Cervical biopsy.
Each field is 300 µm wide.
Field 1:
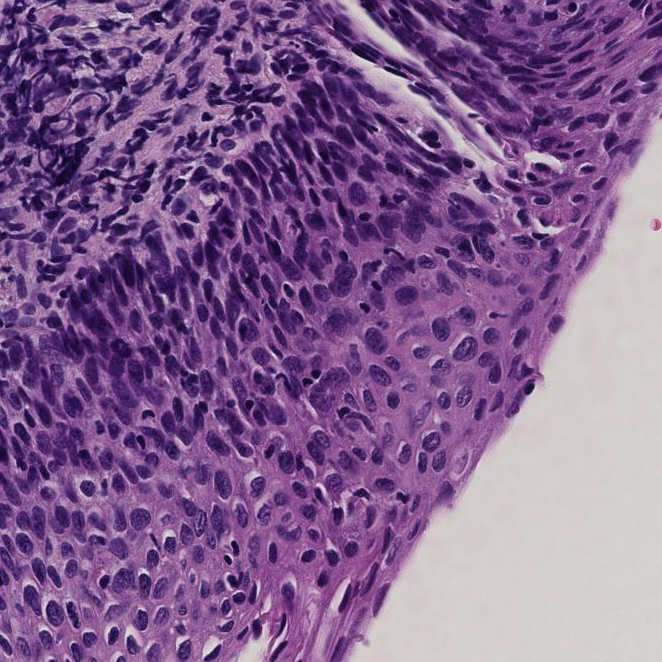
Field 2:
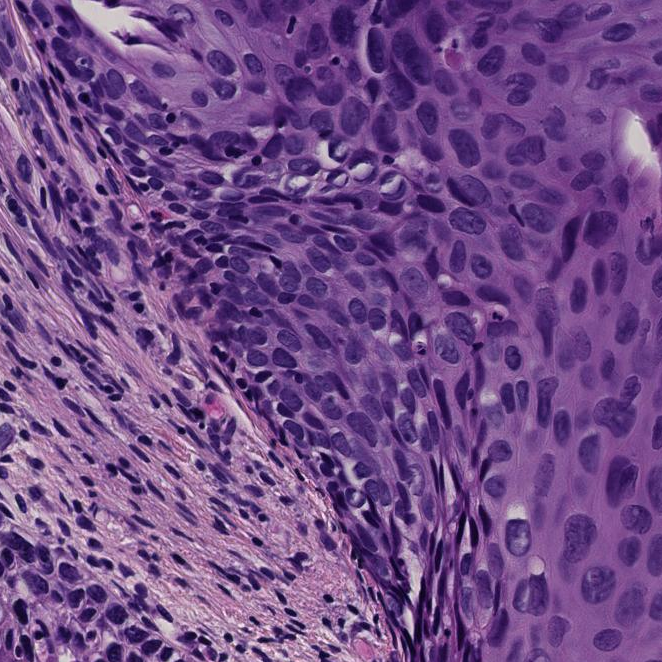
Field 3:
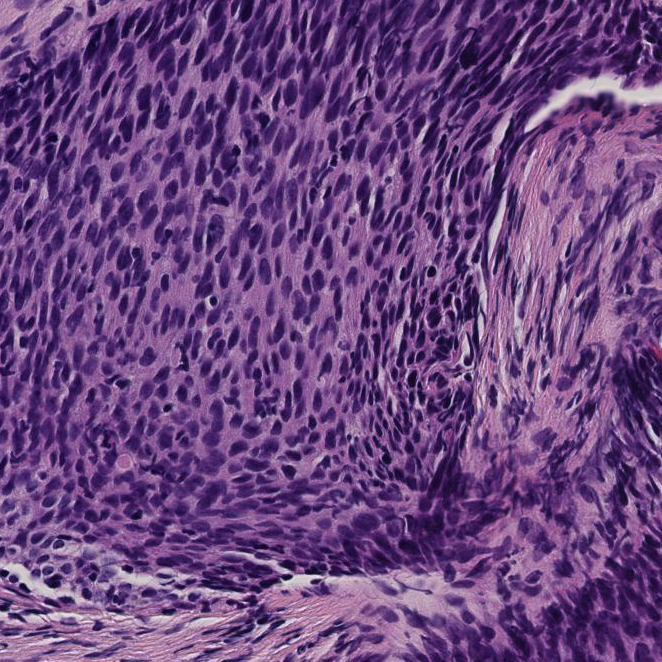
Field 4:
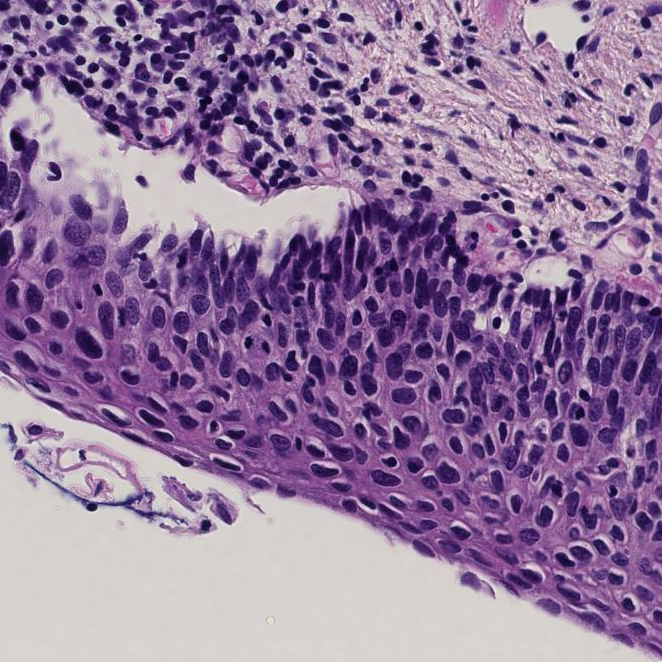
Field 1: high-grade squamous intraepithelial lesion.
Field 2: high-grade squamous intraepithelial lesion.
Field 3: high-grade squamous intraepithelial lesion.
Field 4: high-grade squamous intraepithelial lesion.